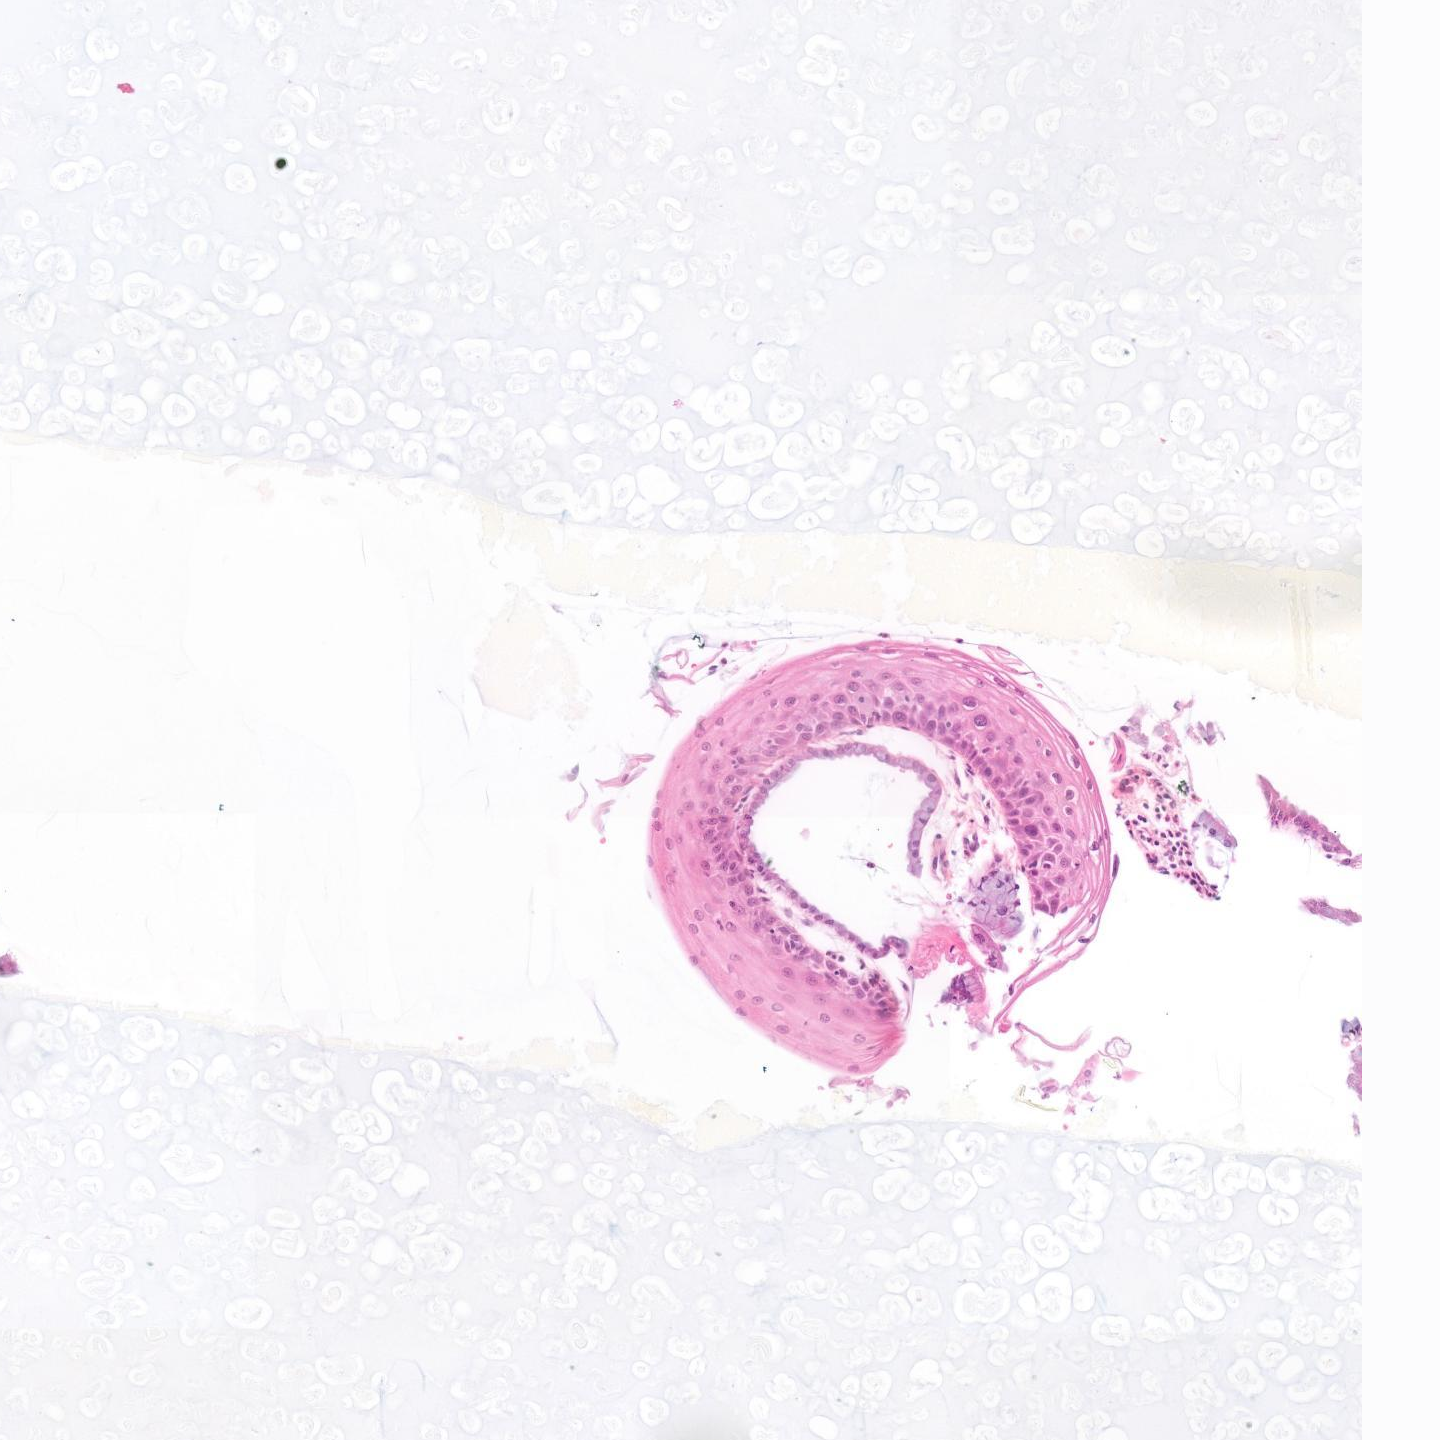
Cervical biopsy.
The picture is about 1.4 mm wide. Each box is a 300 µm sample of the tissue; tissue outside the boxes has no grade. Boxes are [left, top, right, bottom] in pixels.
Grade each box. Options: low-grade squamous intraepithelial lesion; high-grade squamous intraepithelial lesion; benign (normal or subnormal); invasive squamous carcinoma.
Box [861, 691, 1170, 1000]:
Low-grade squamous intraepithelial lesion.